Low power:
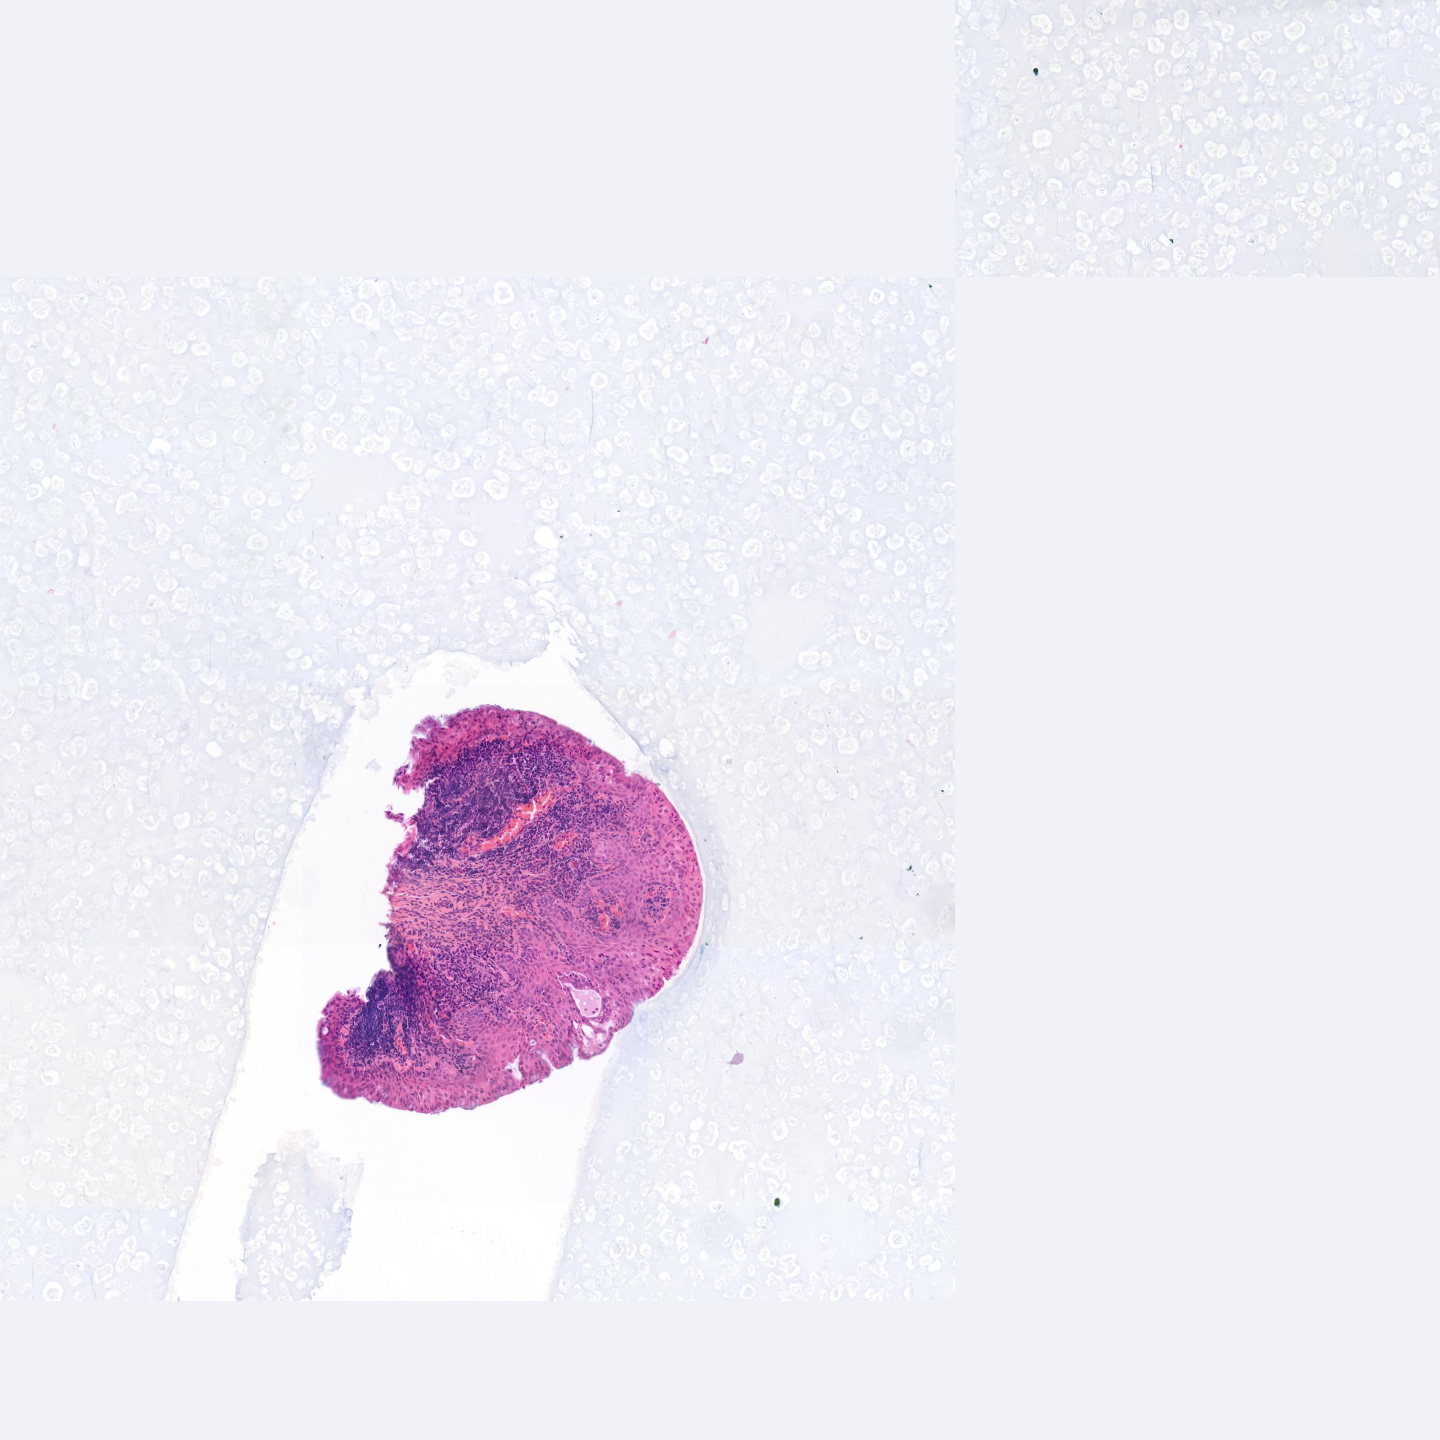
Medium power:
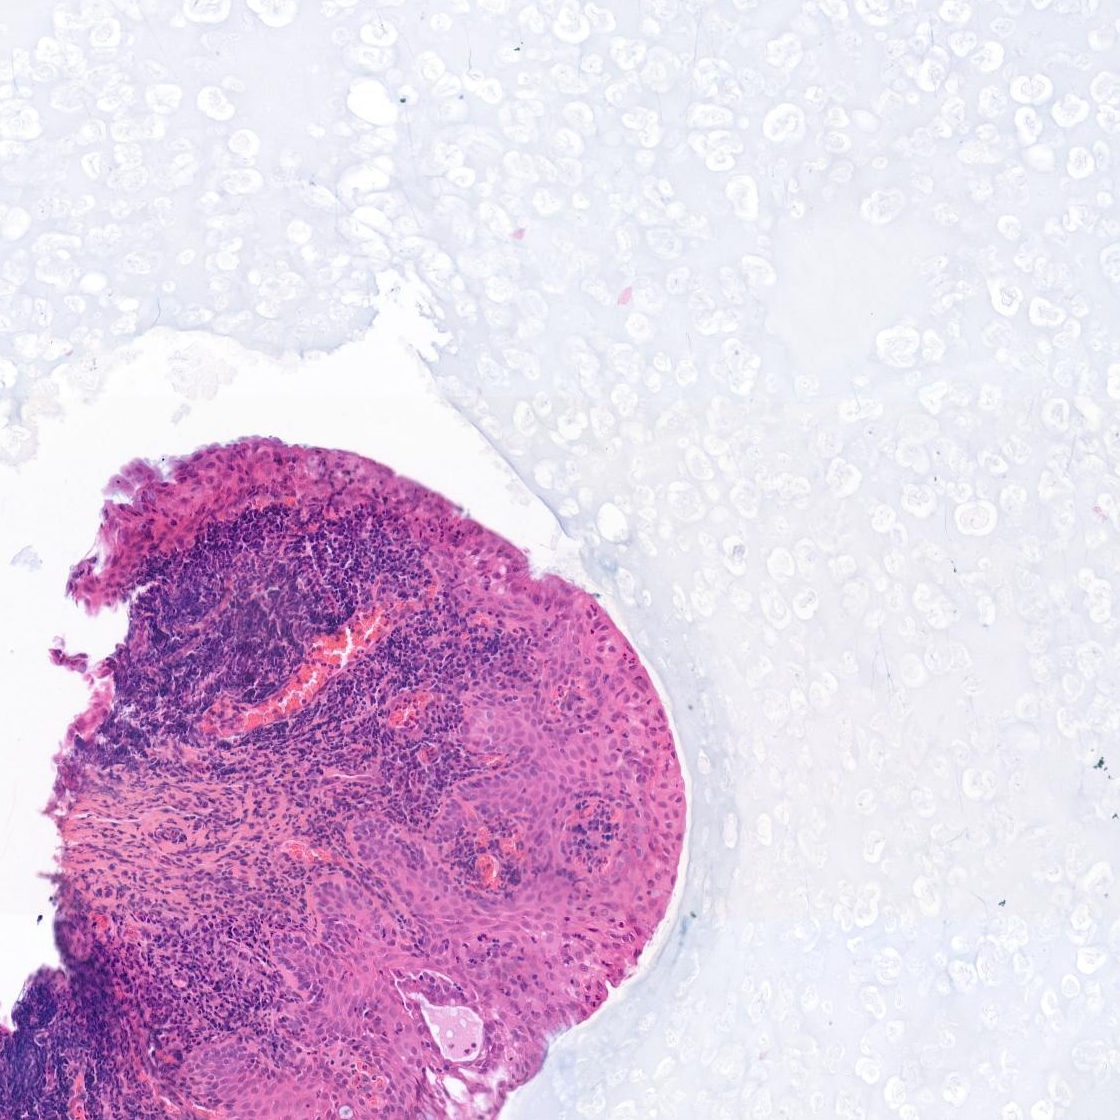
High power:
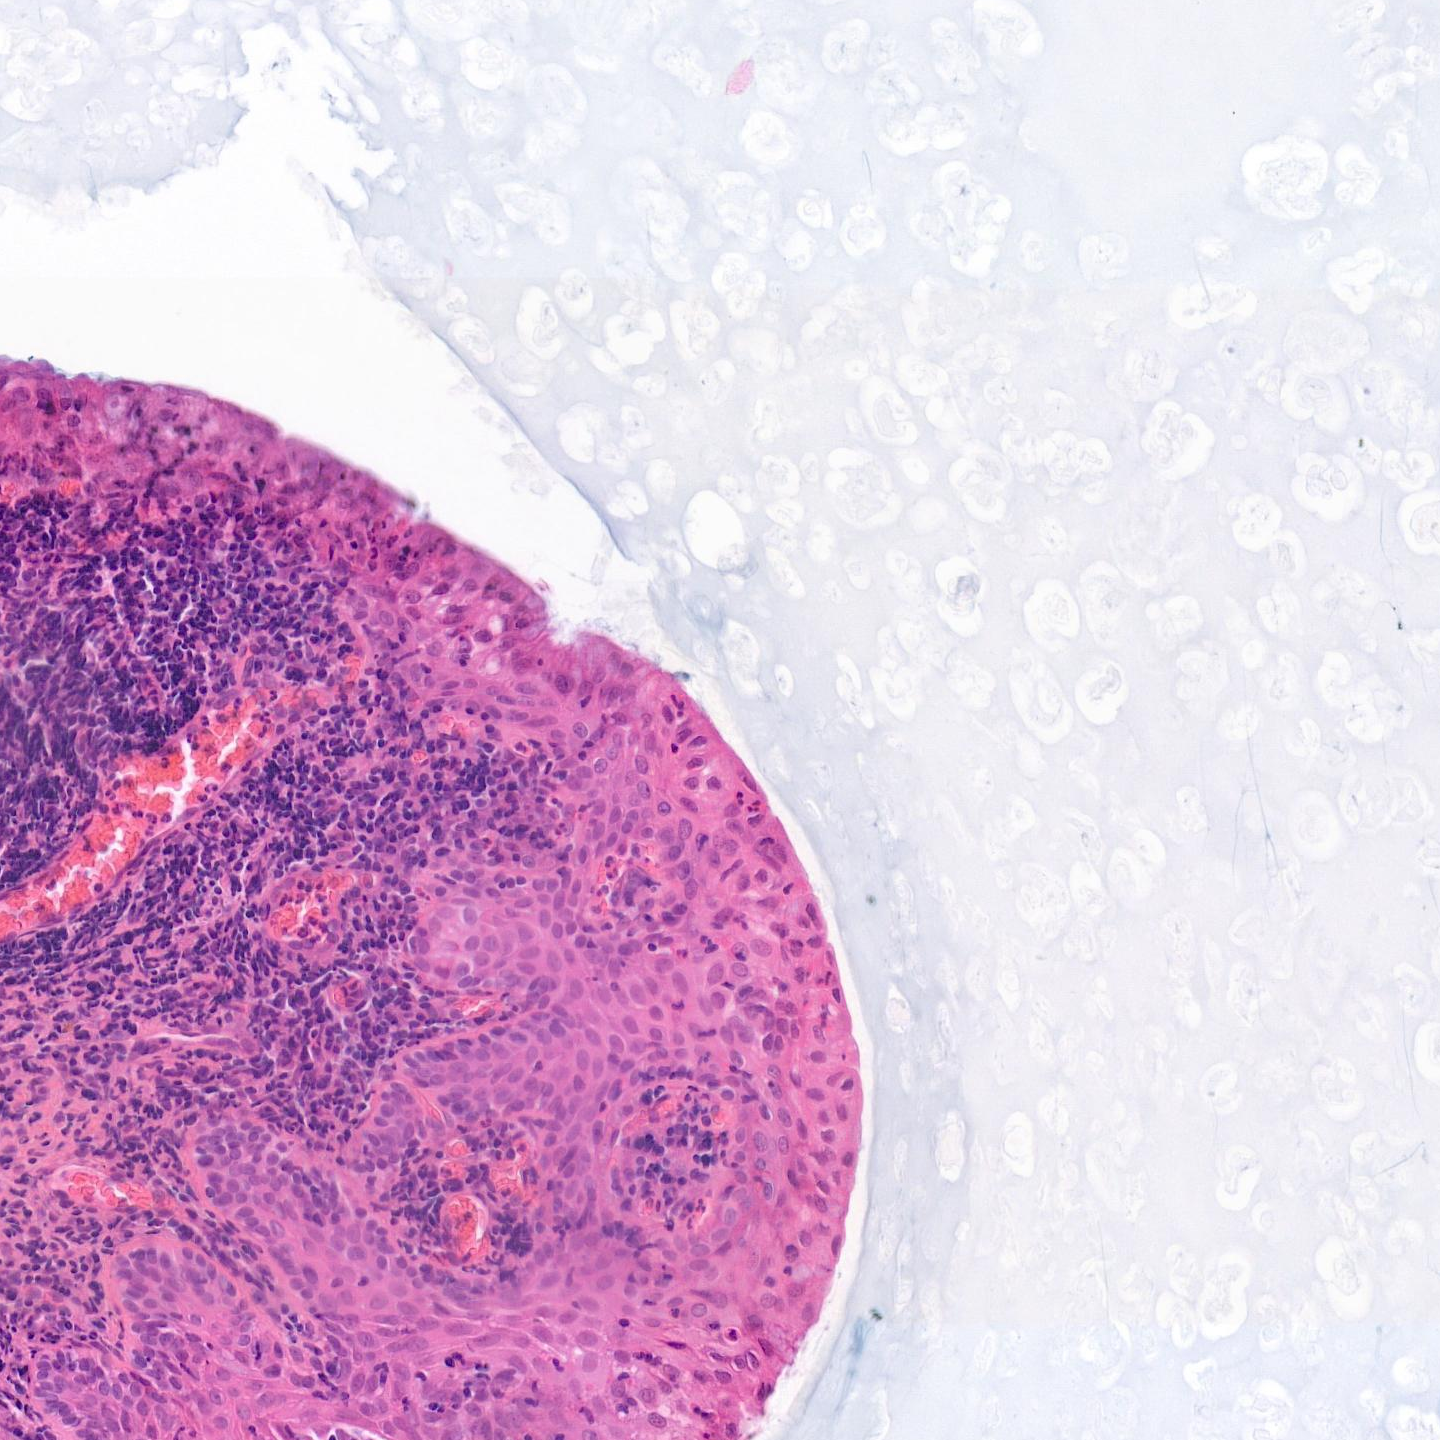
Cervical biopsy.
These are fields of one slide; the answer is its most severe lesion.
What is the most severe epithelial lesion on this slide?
Most severe finding on the slide: benign.